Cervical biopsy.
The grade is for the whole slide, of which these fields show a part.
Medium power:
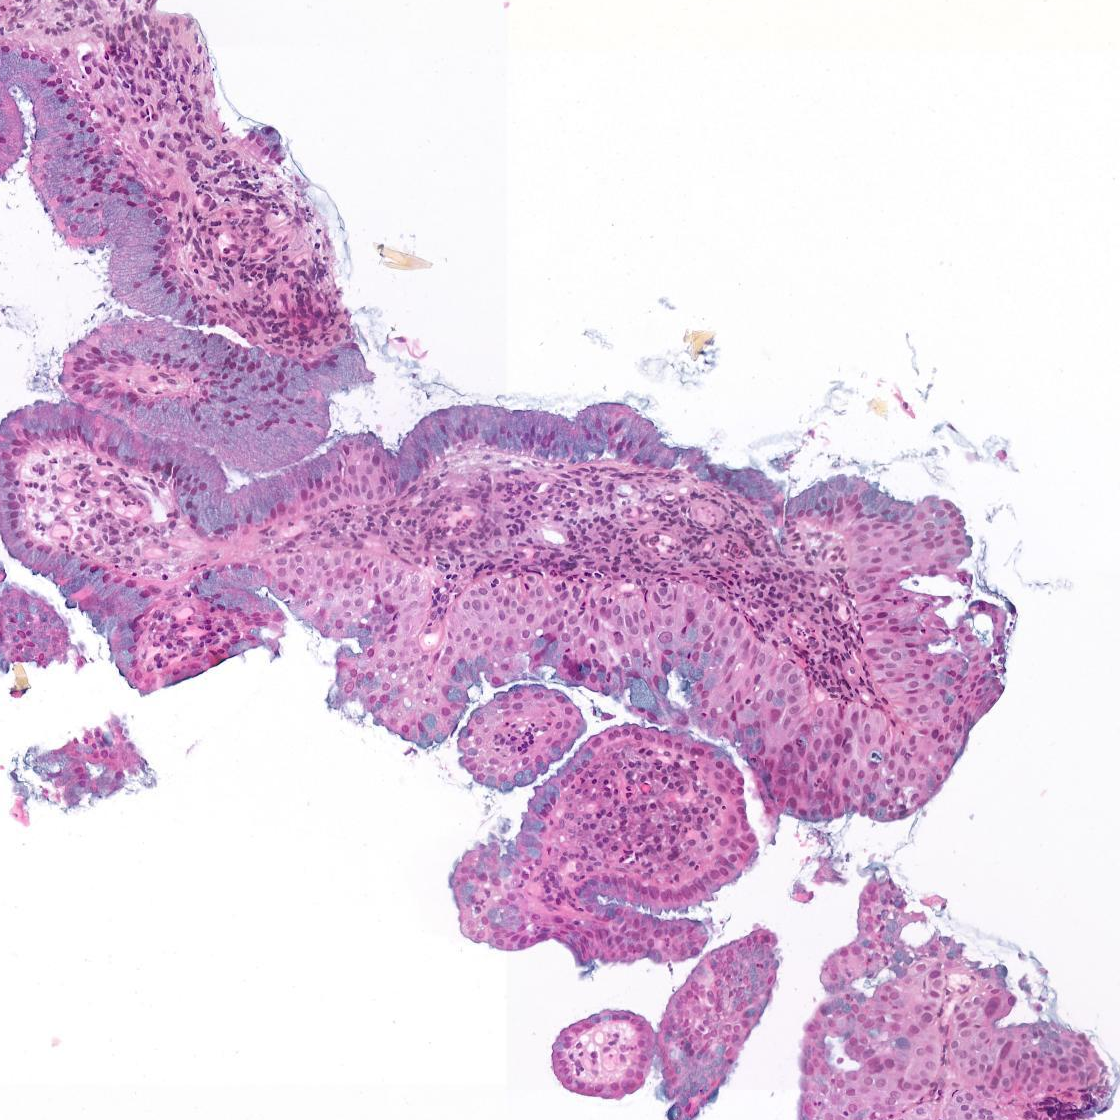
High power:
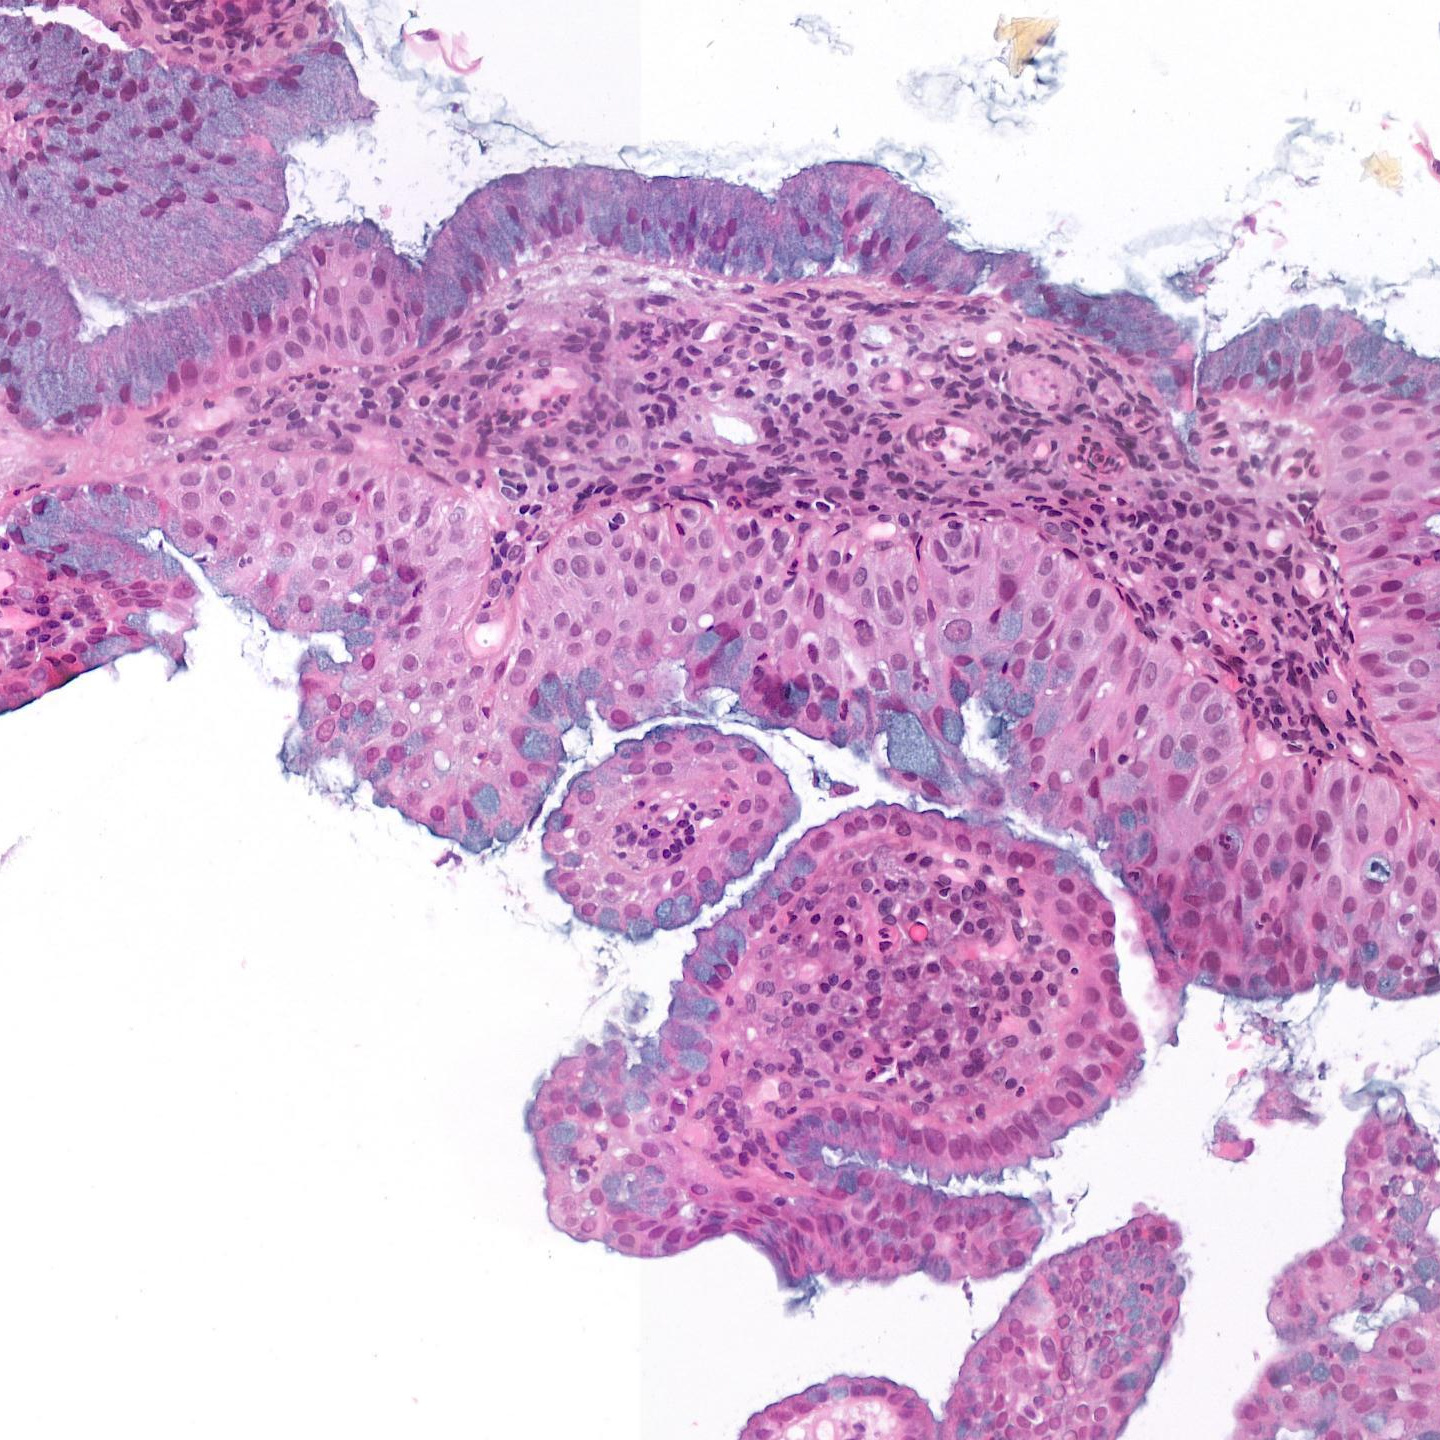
Most severe finding on the slide: benign (normal or subnormal).